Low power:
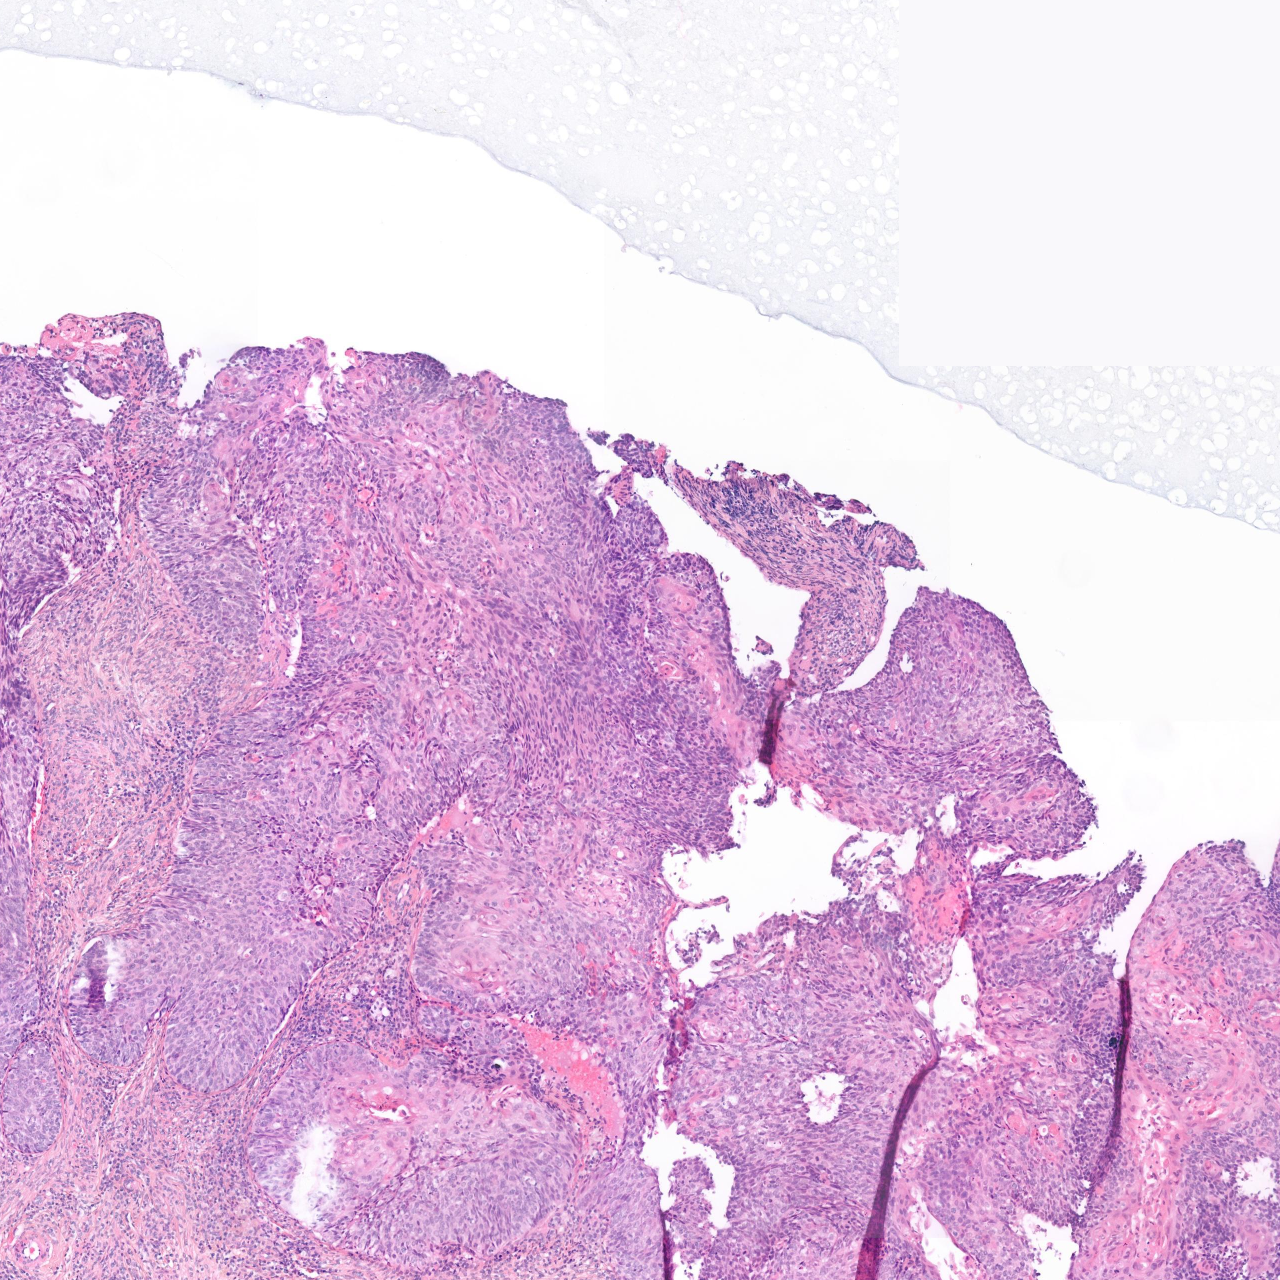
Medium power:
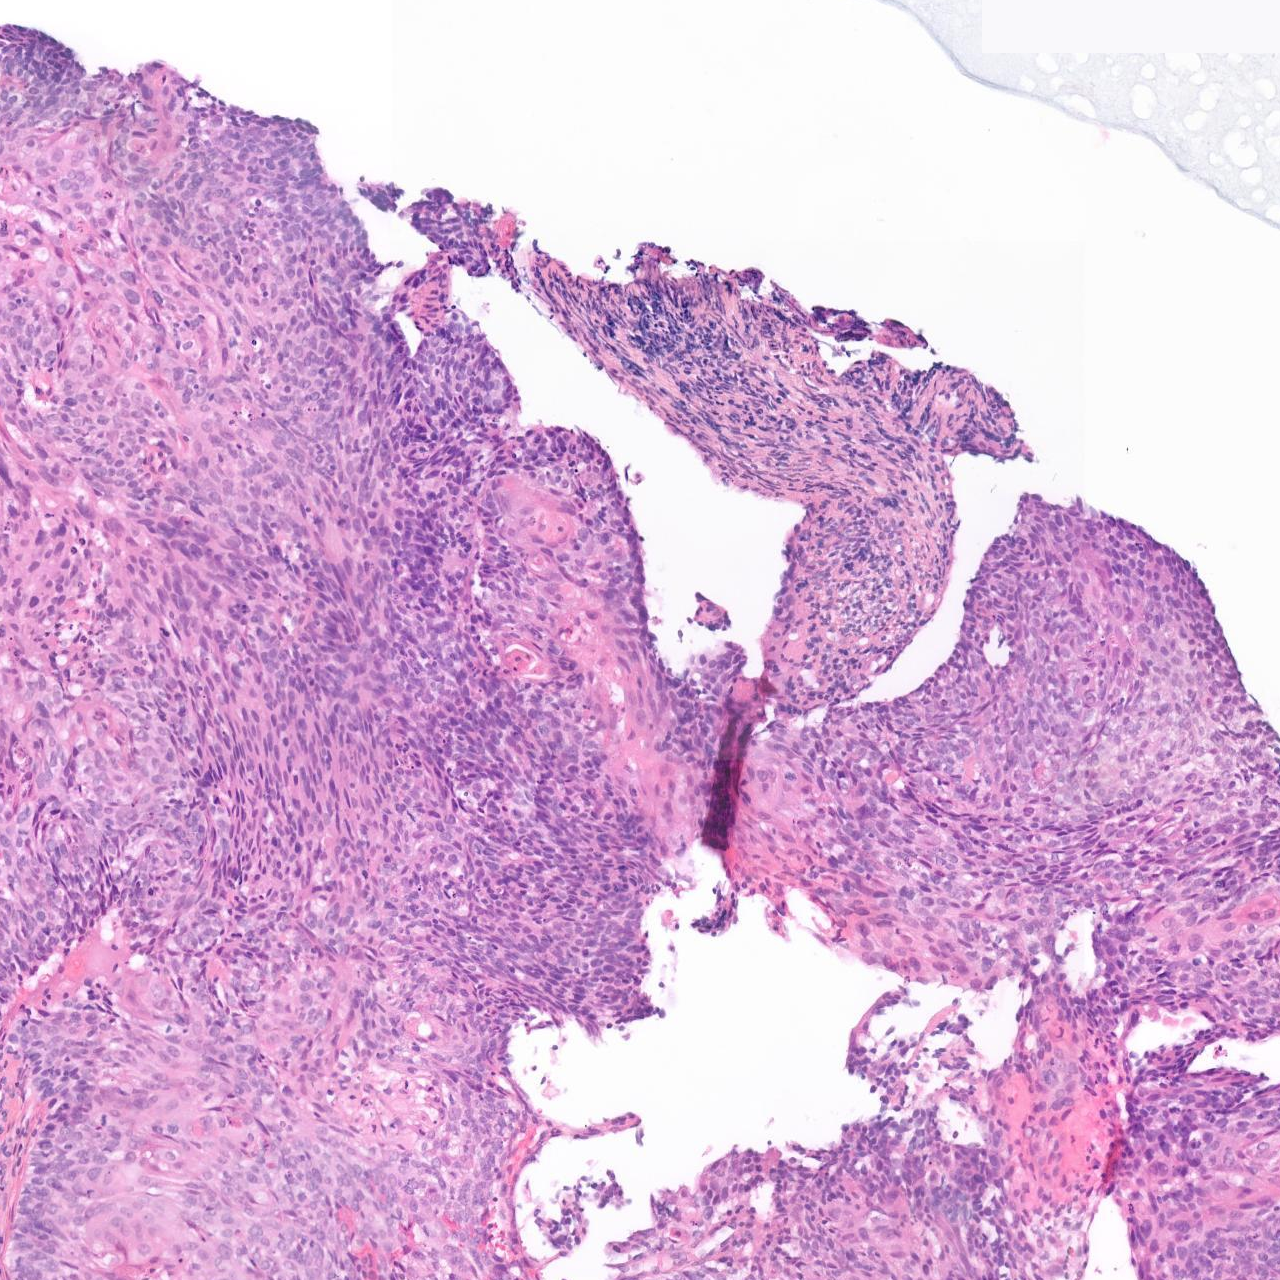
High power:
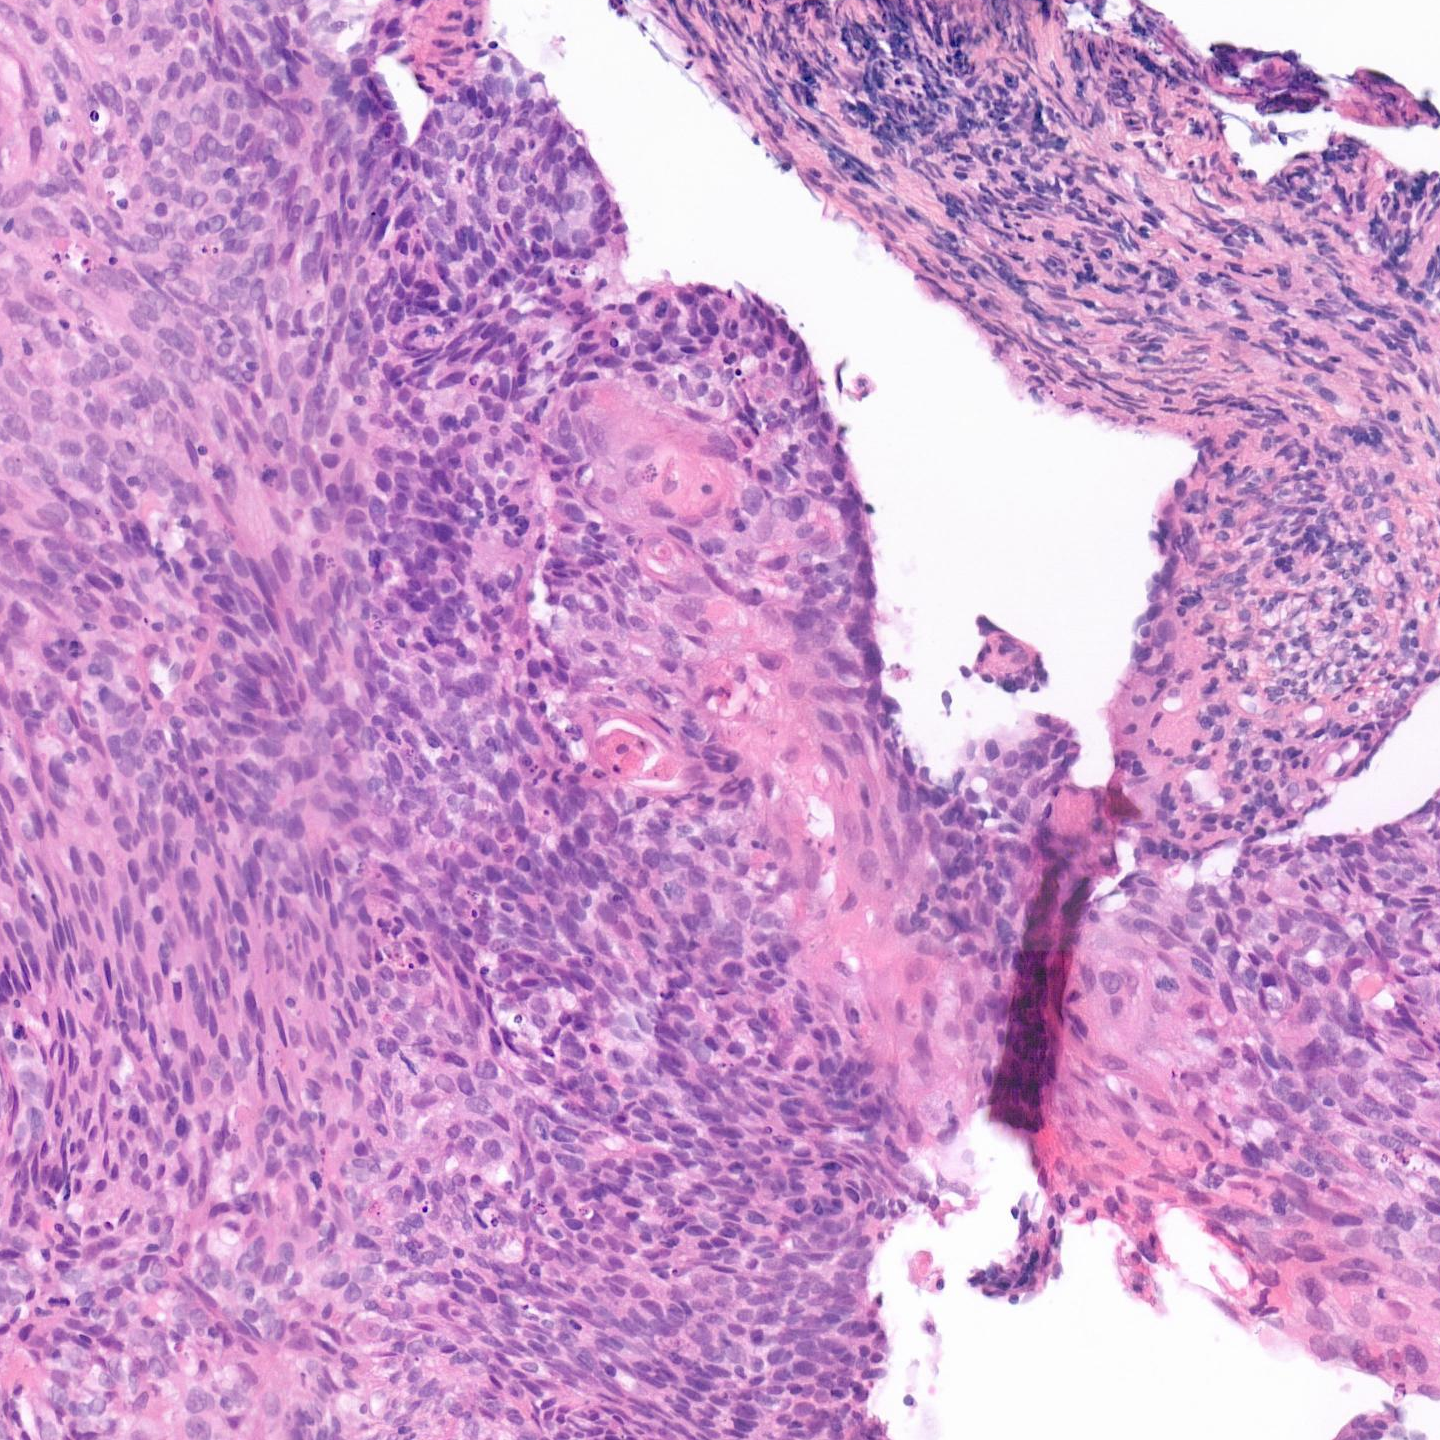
Biopsy of the uterine cervix.
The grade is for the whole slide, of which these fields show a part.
Invasive squamous carcinoma.